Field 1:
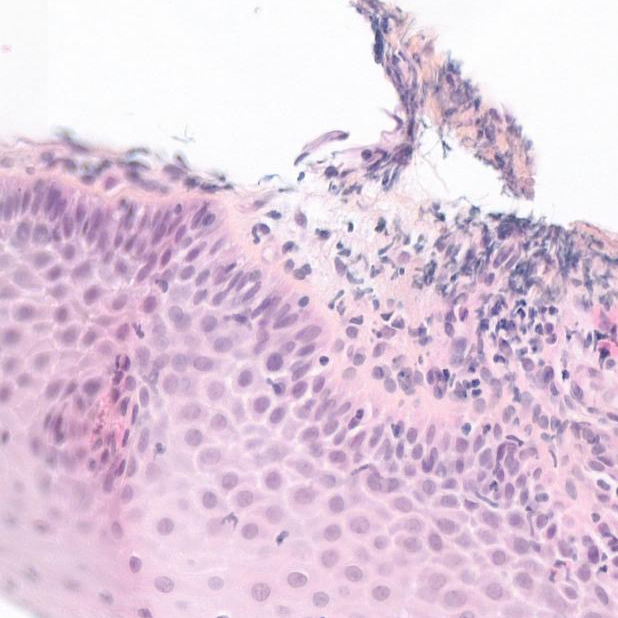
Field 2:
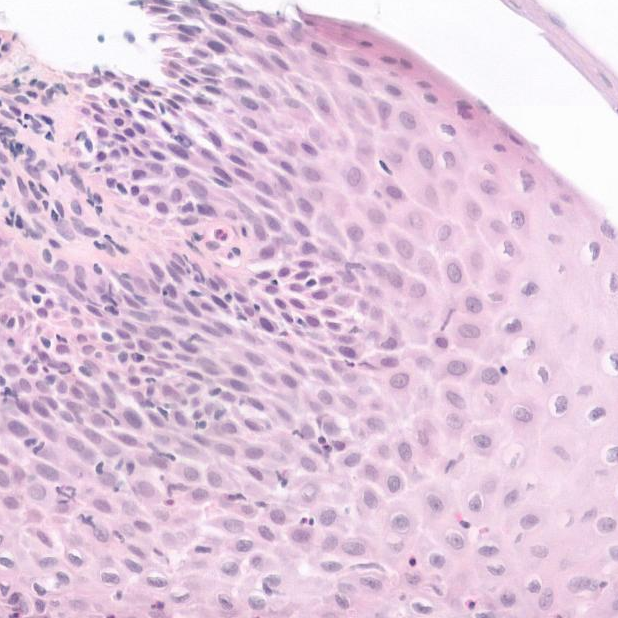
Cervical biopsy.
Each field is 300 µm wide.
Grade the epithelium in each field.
Field 1: benign.
Field 2: benign.